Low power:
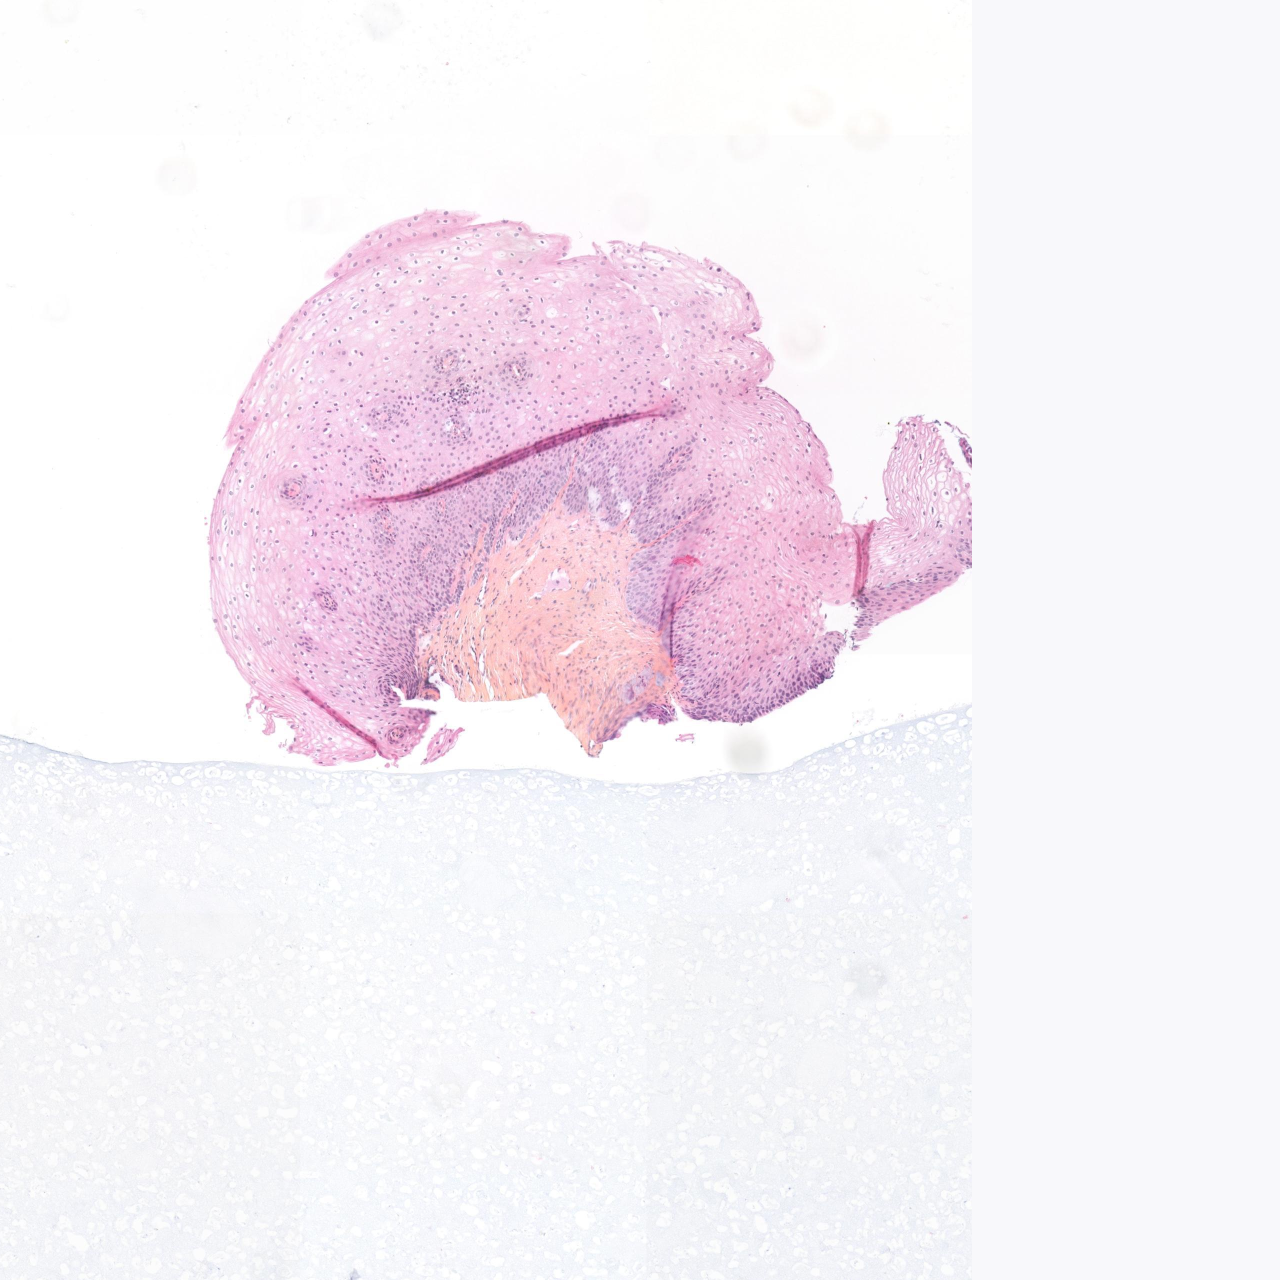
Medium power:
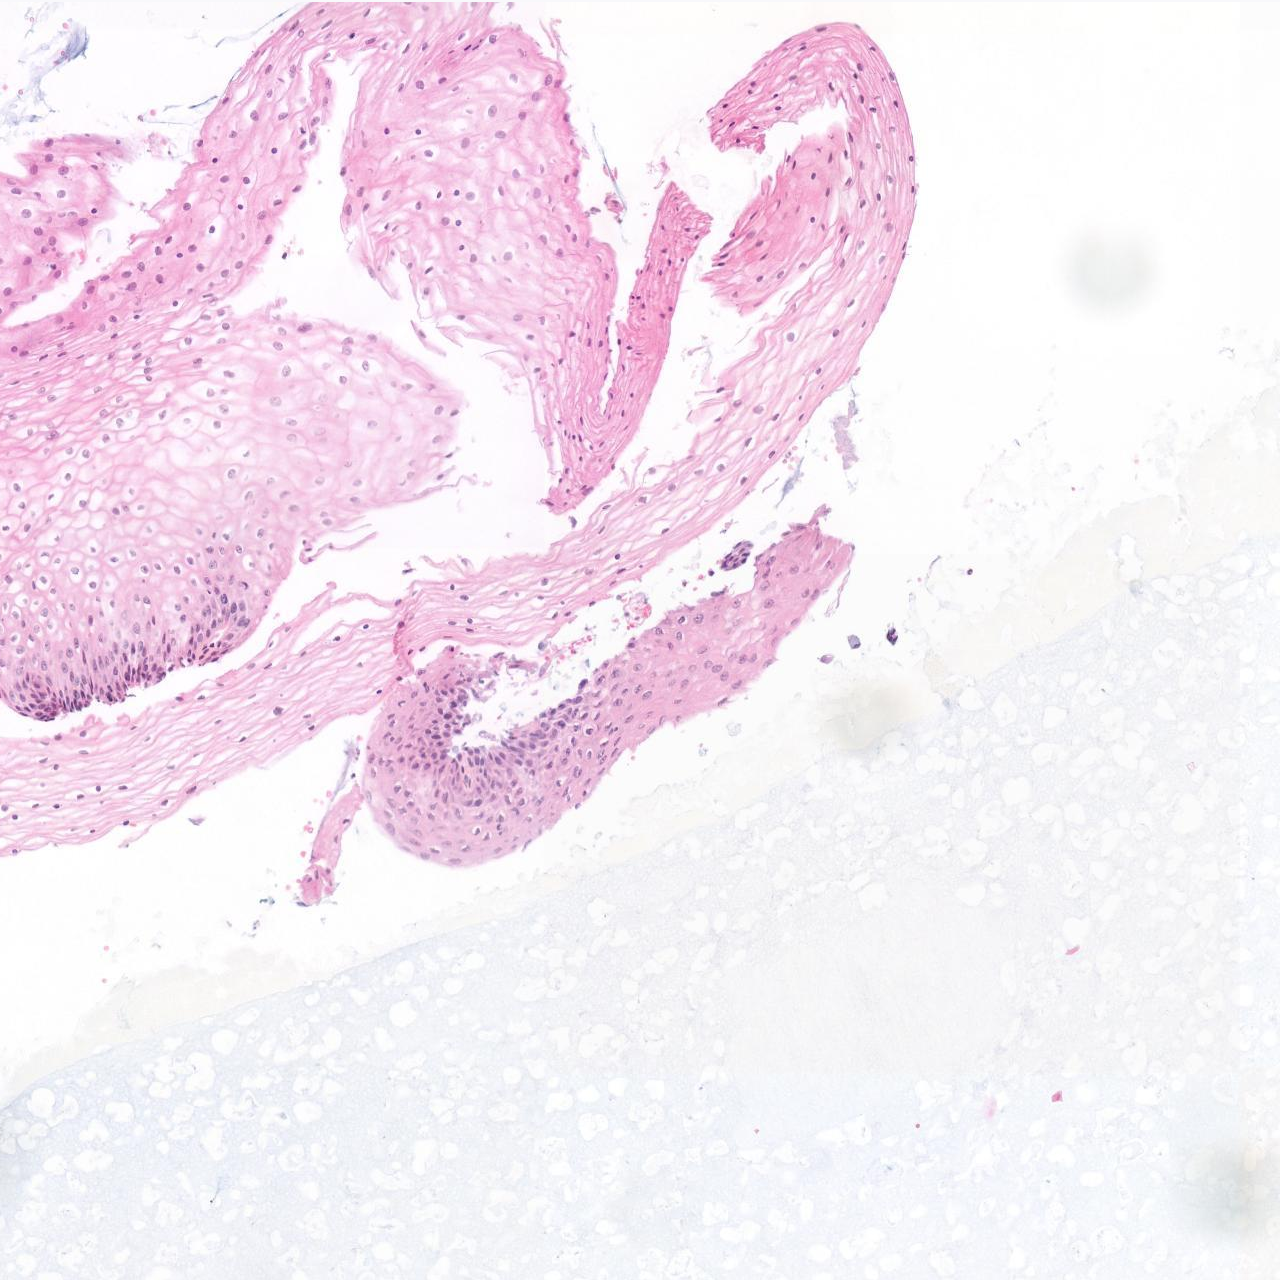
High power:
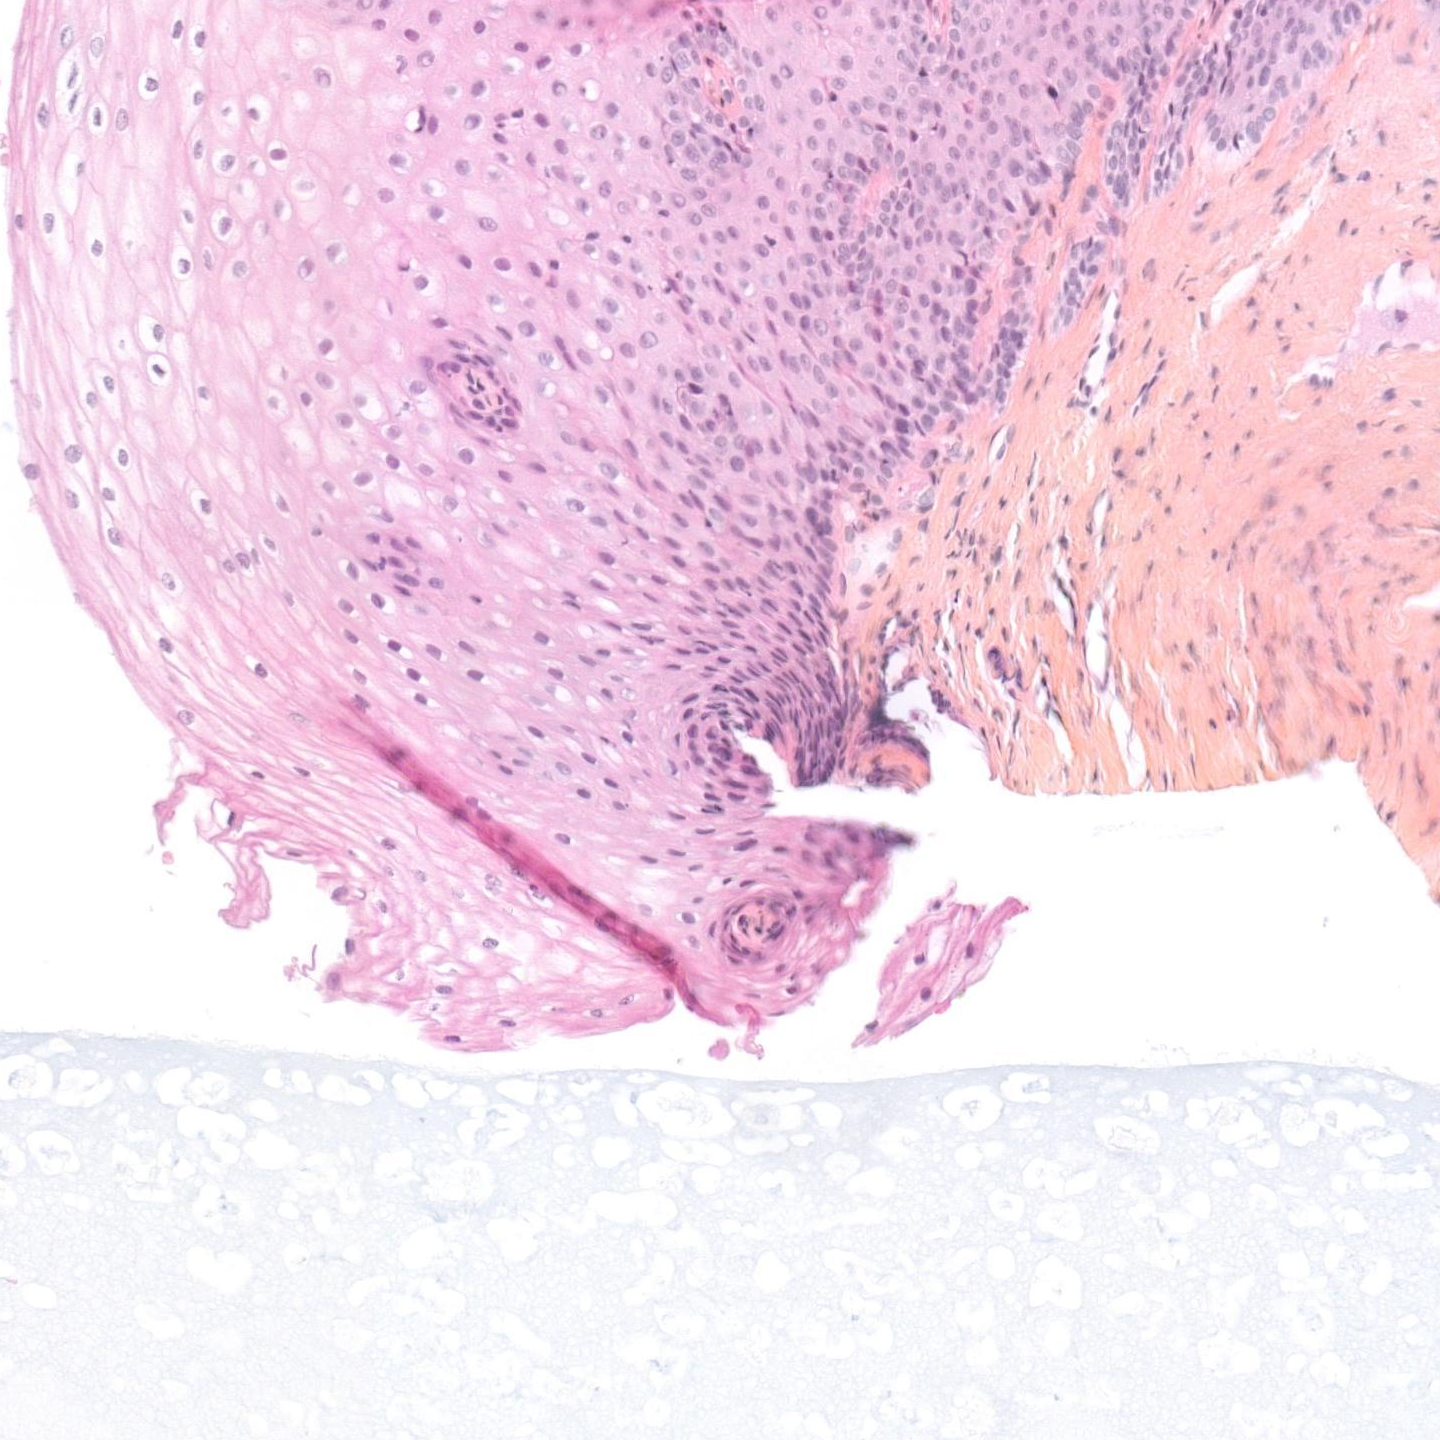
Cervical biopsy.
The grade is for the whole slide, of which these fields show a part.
Most severe finding on the slide: benign (normal or subnormal).